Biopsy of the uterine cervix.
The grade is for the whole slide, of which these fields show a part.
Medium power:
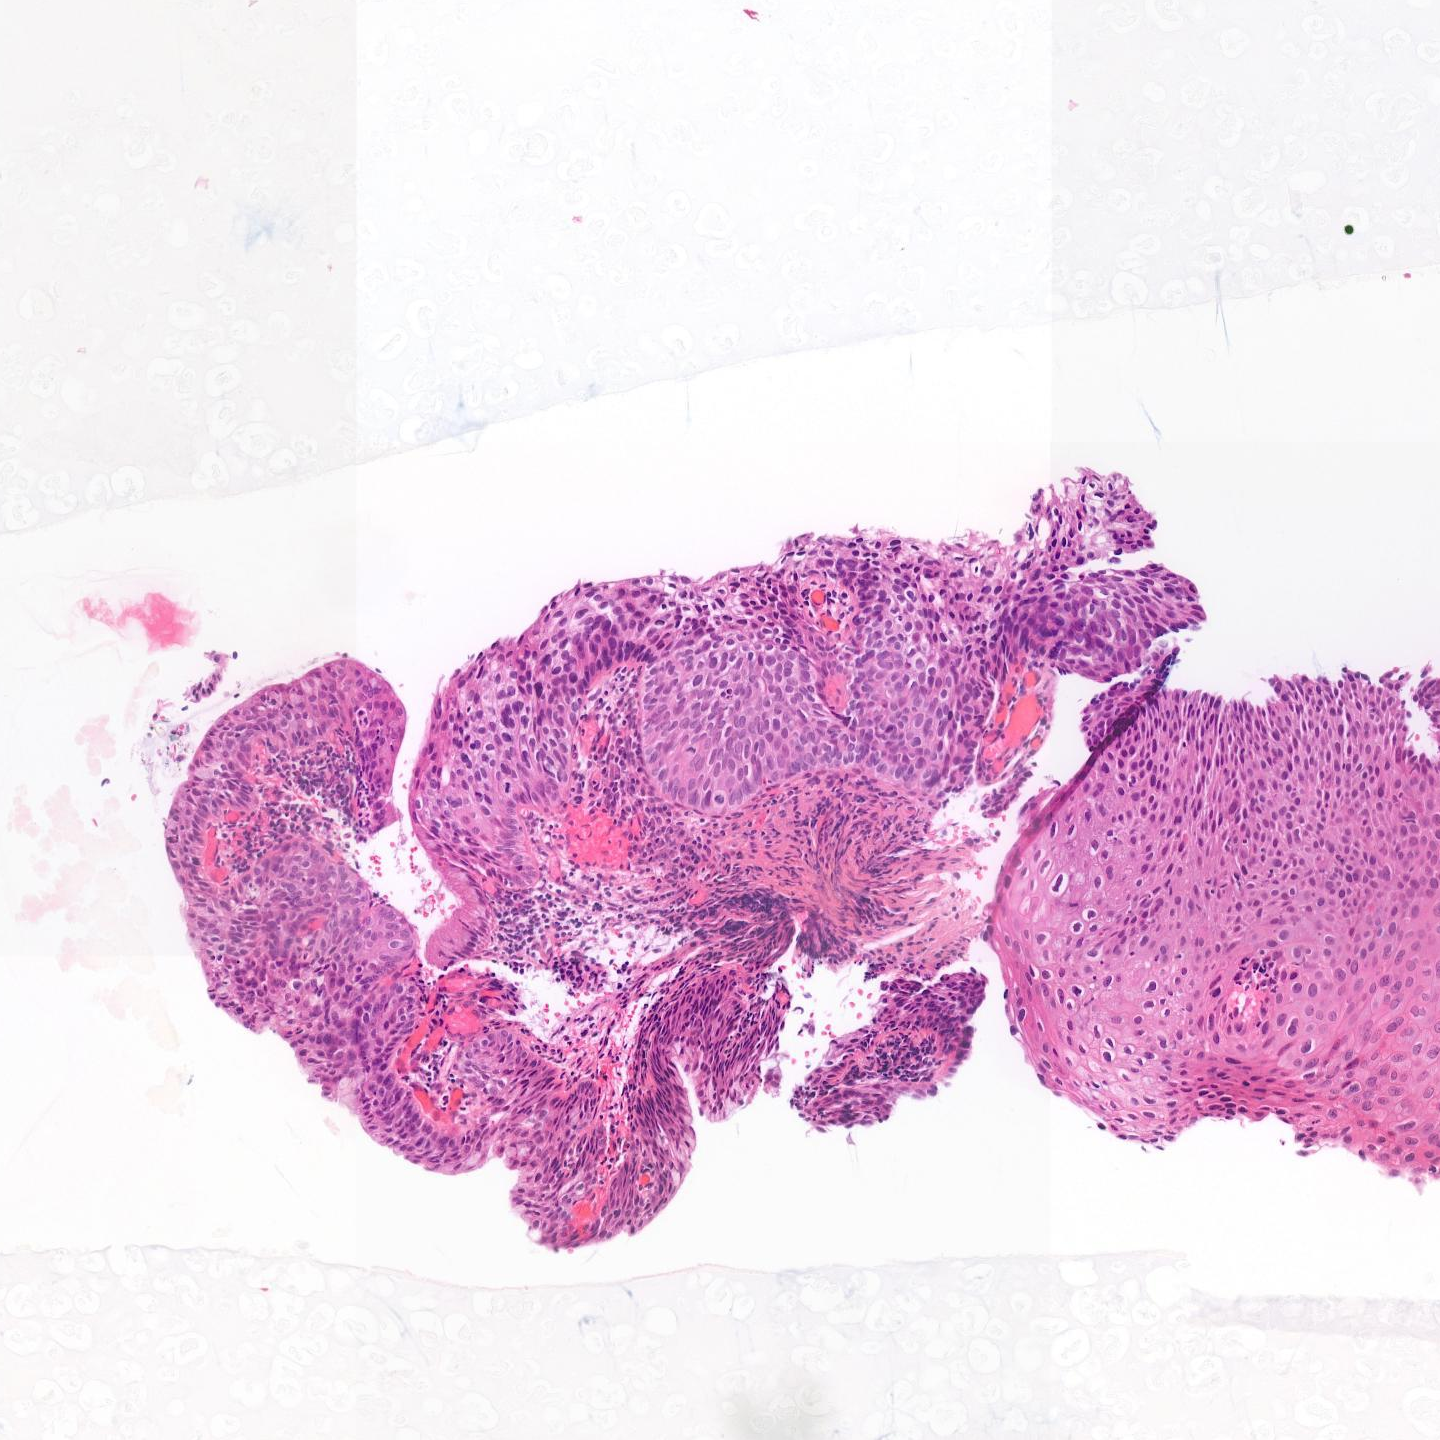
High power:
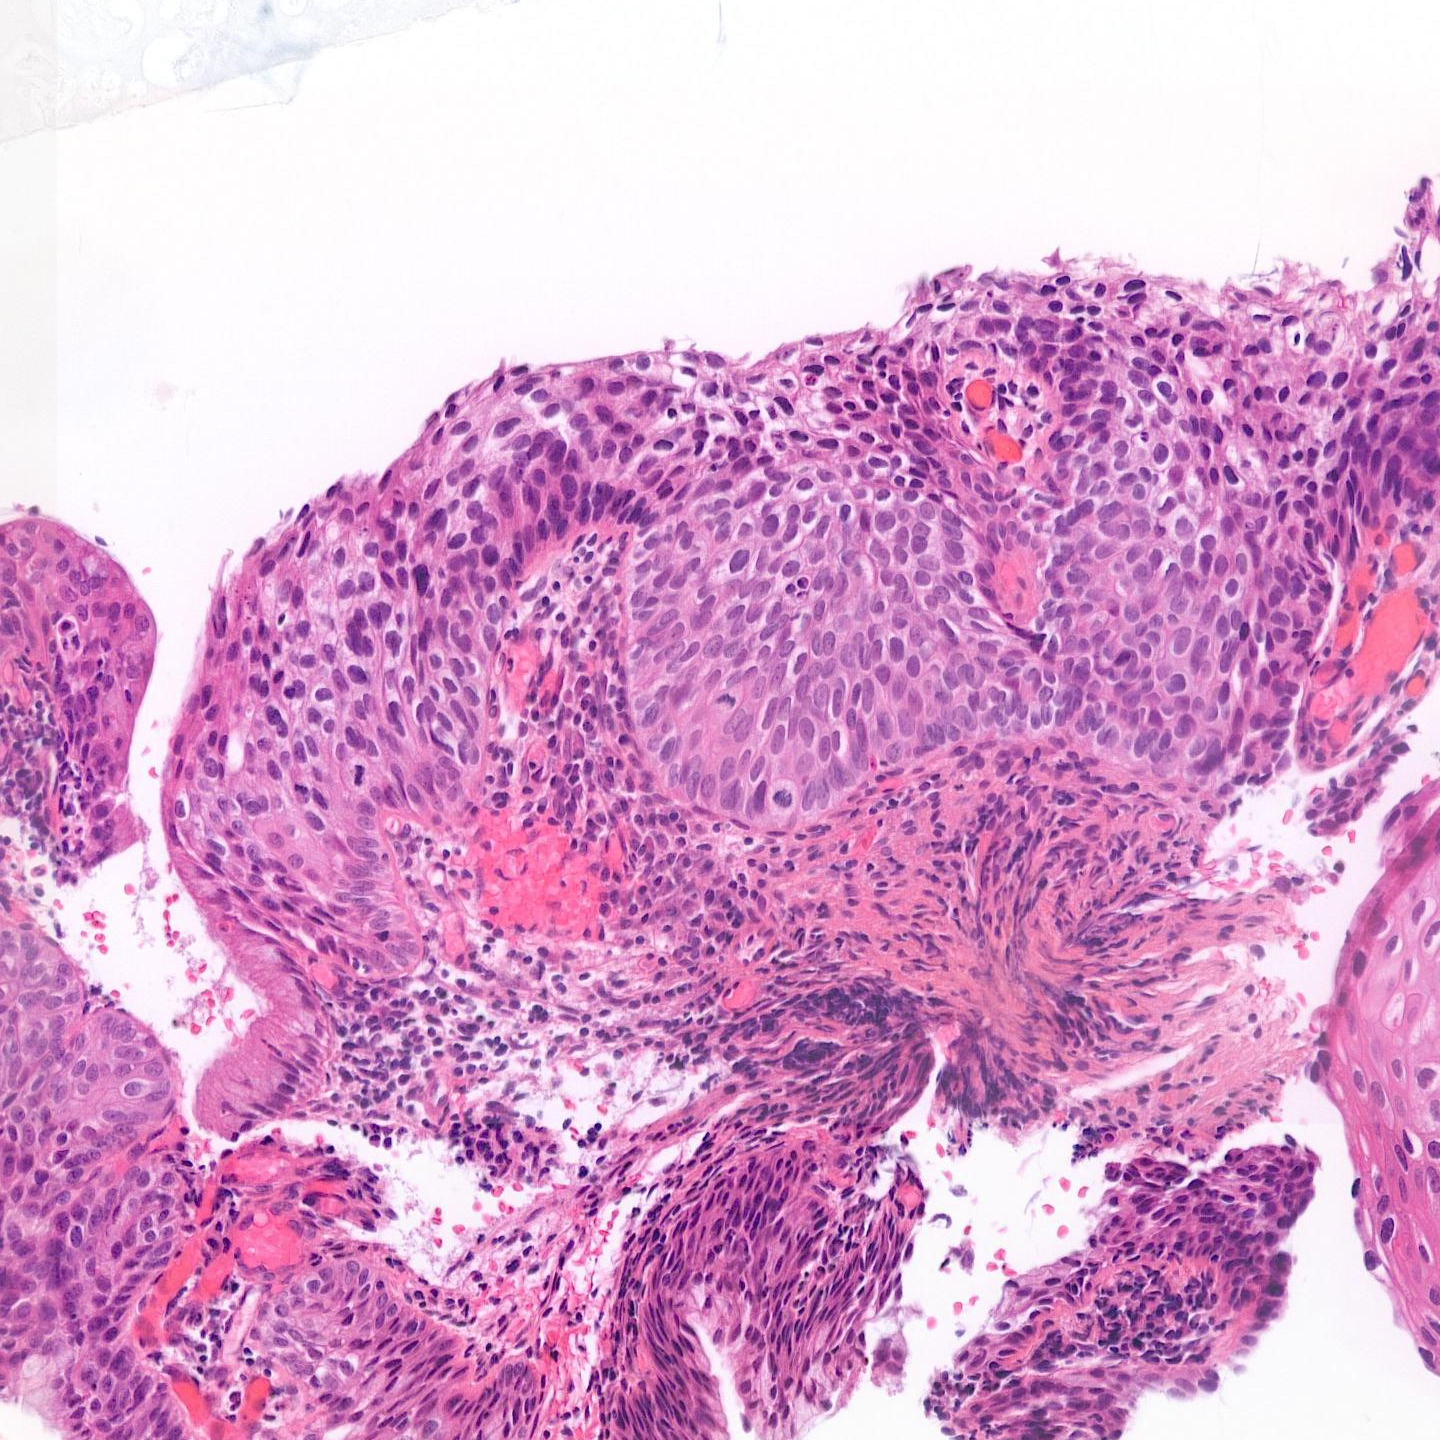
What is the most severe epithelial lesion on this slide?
Most severe finding on the slide: high-grade squamous intraepithelial lesion.